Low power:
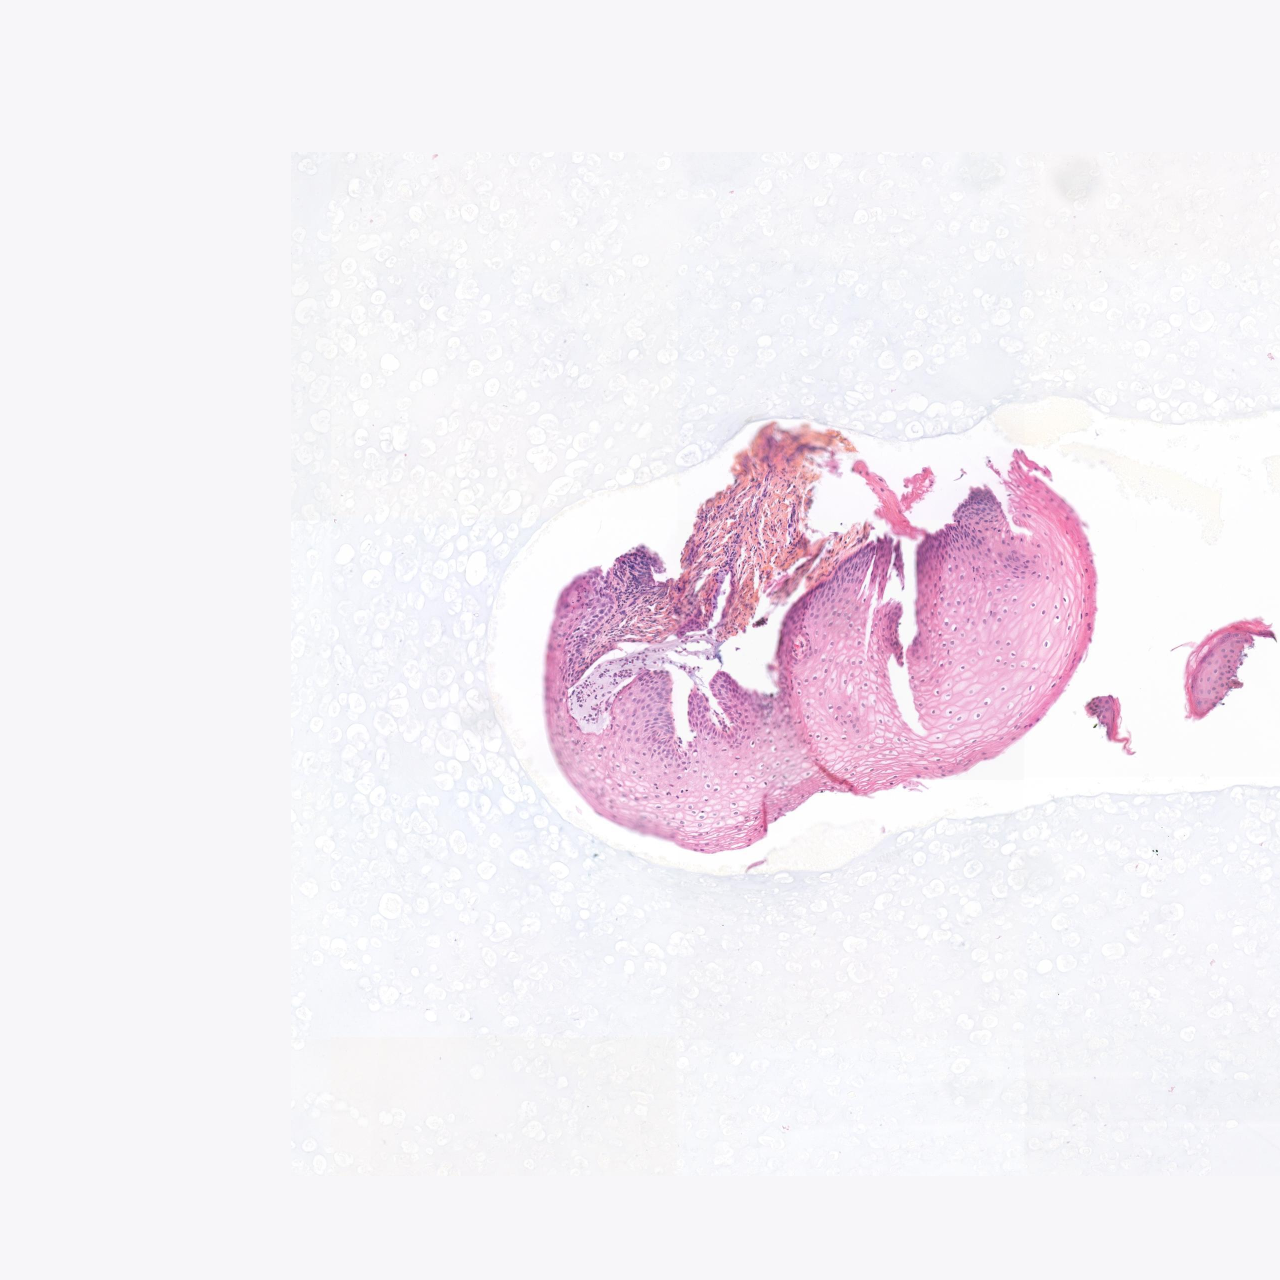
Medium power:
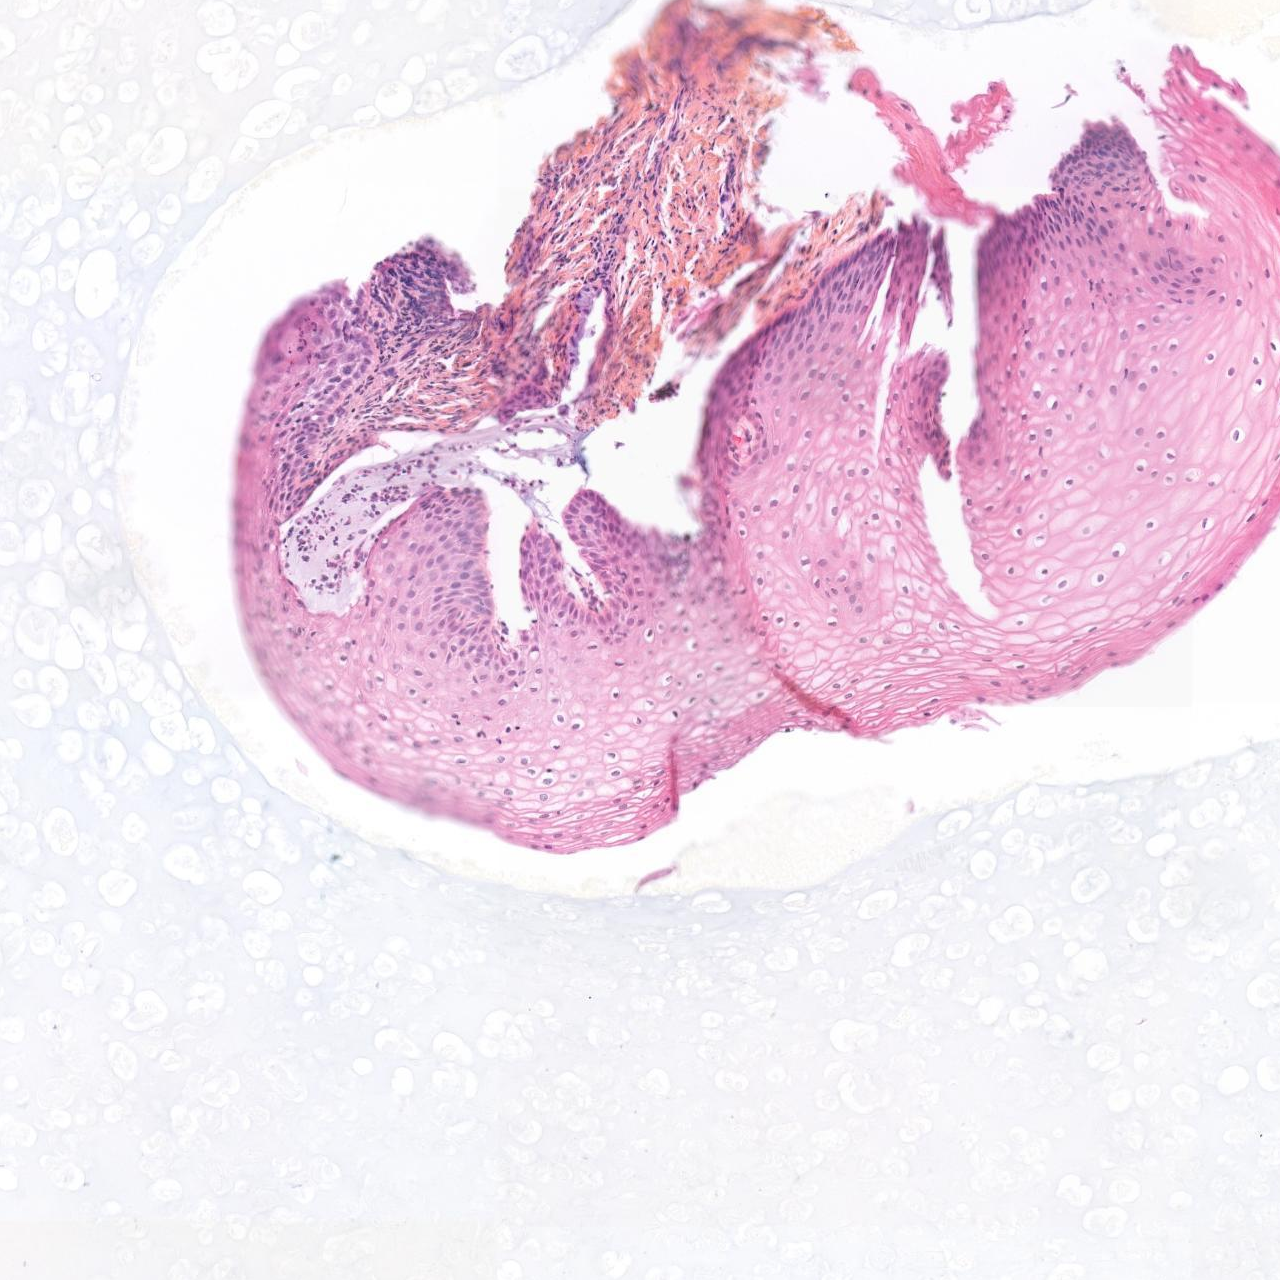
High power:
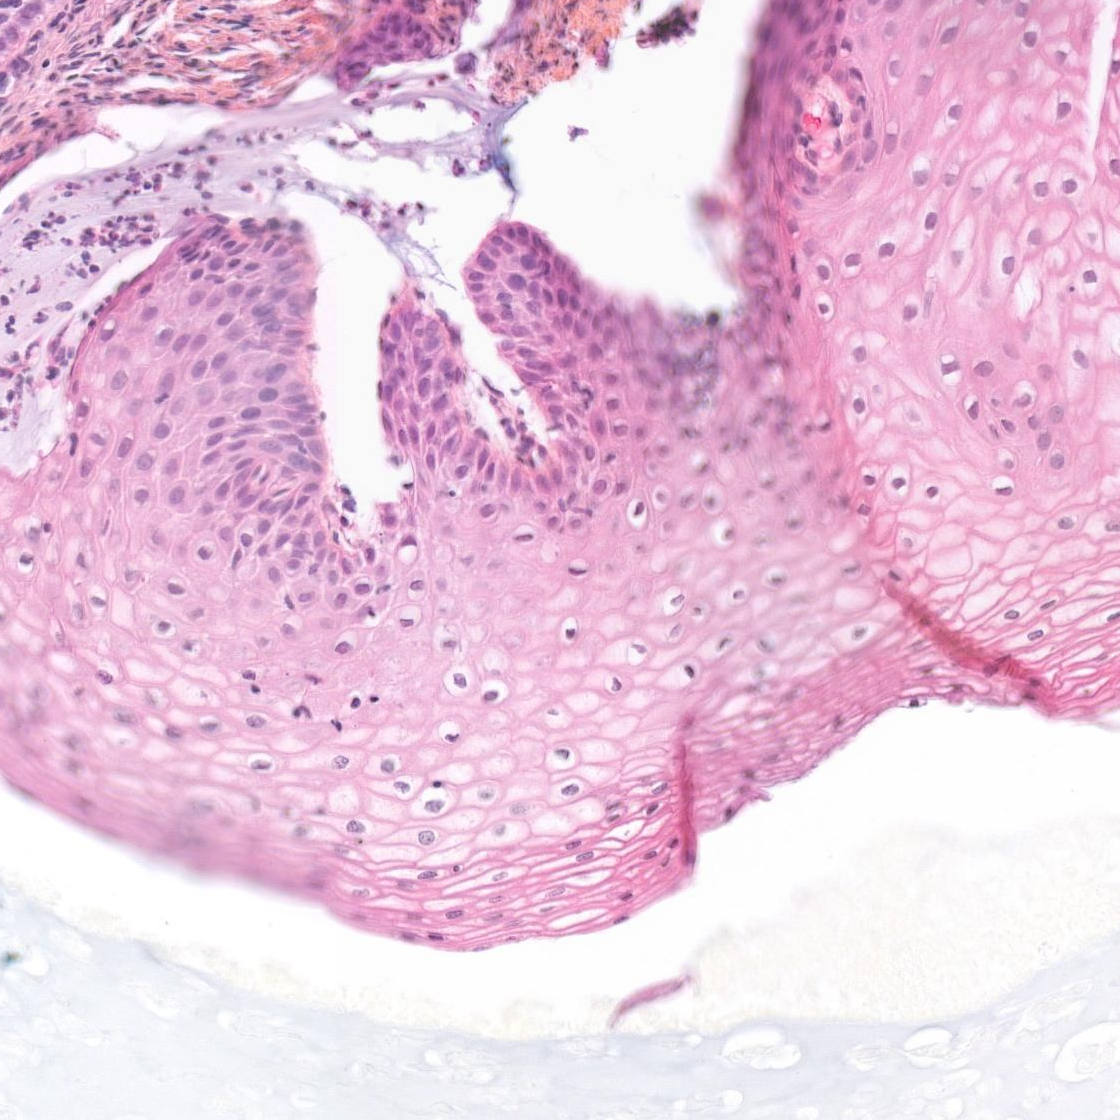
Biopsy of the uterine cervix.
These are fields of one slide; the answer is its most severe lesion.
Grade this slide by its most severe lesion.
Slide grade: benign.